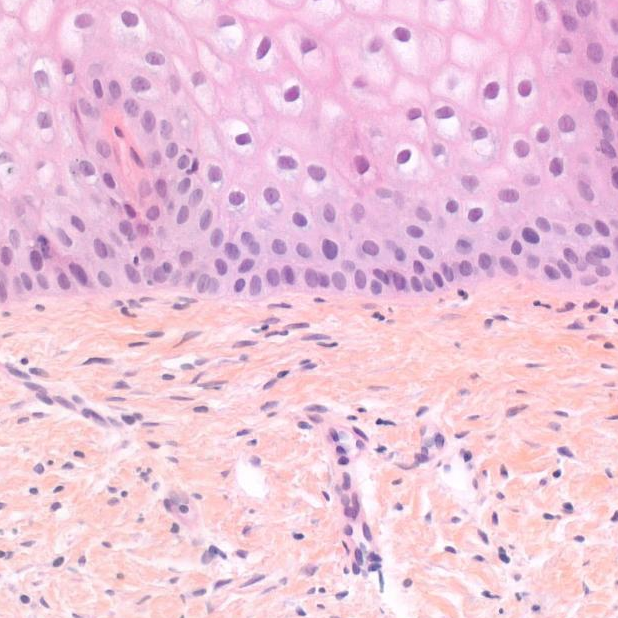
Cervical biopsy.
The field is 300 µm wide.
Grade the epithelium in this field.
Benign.